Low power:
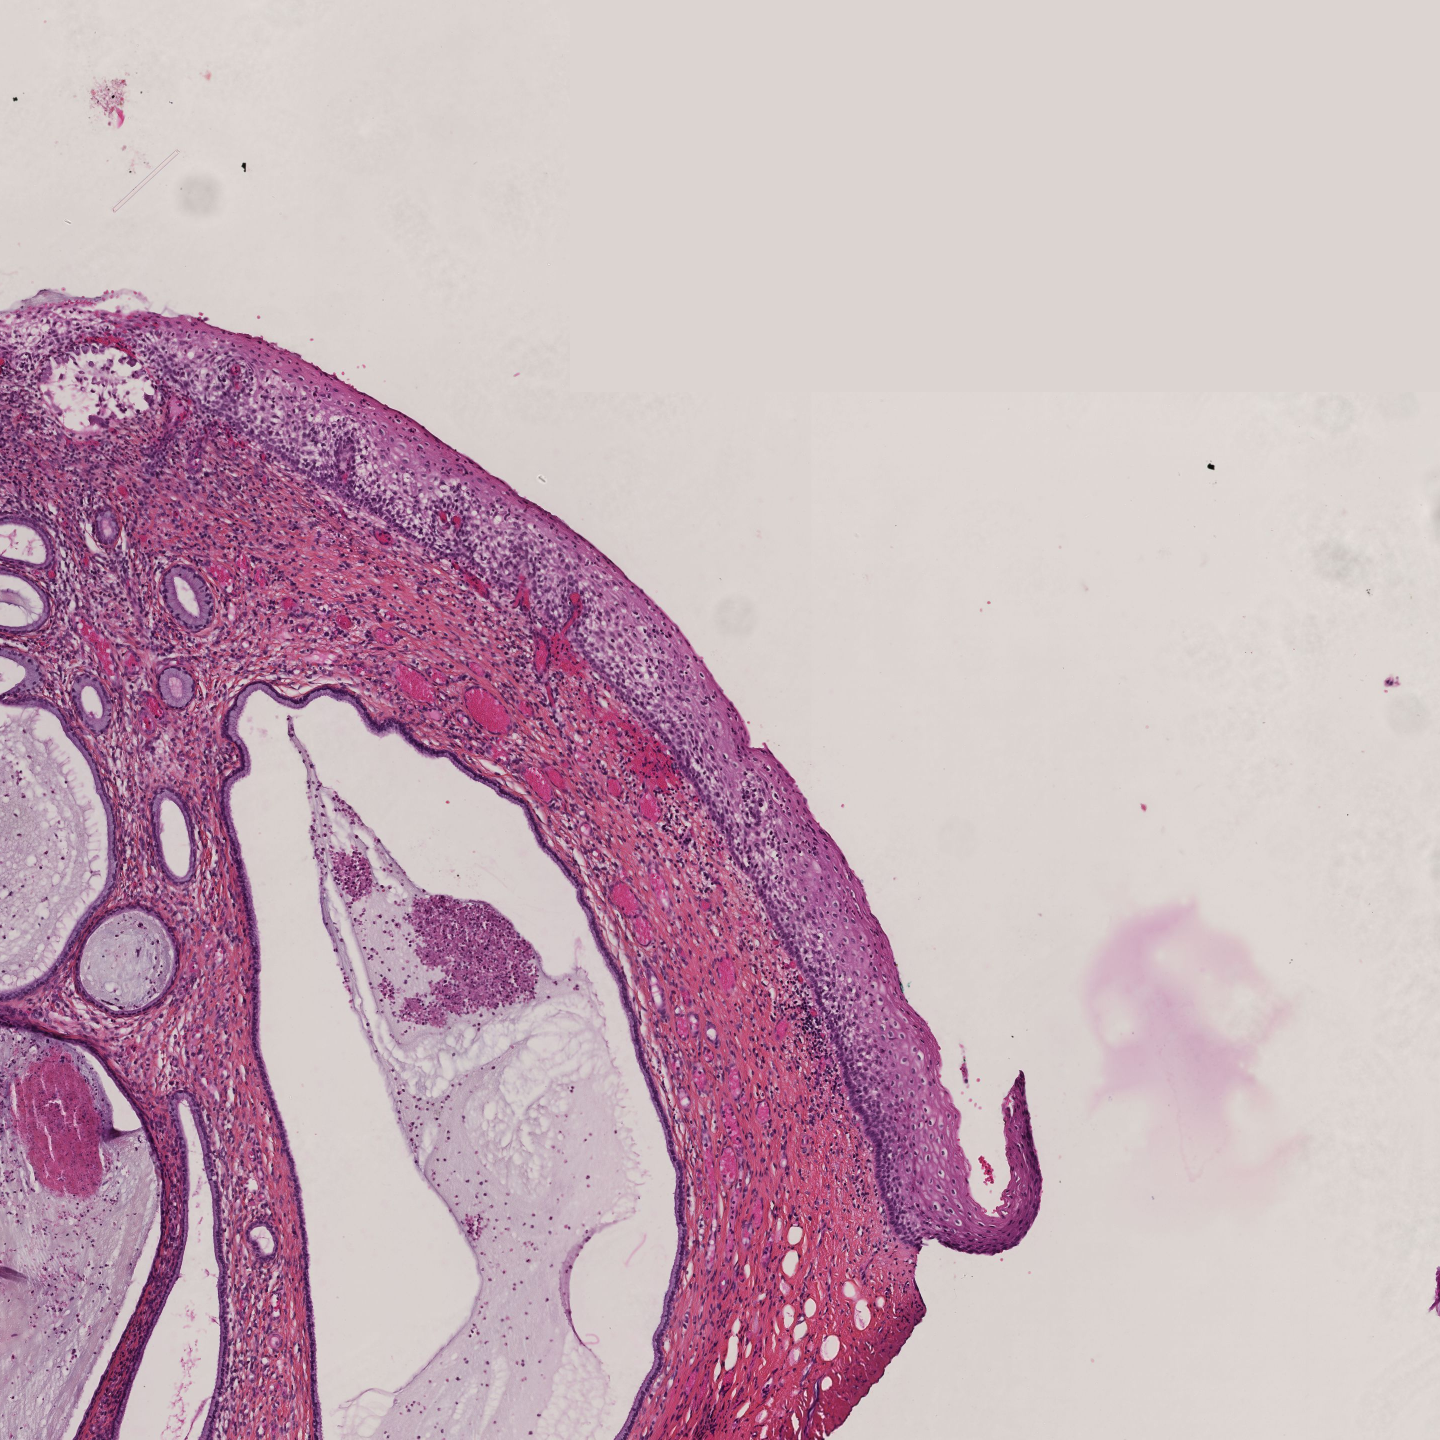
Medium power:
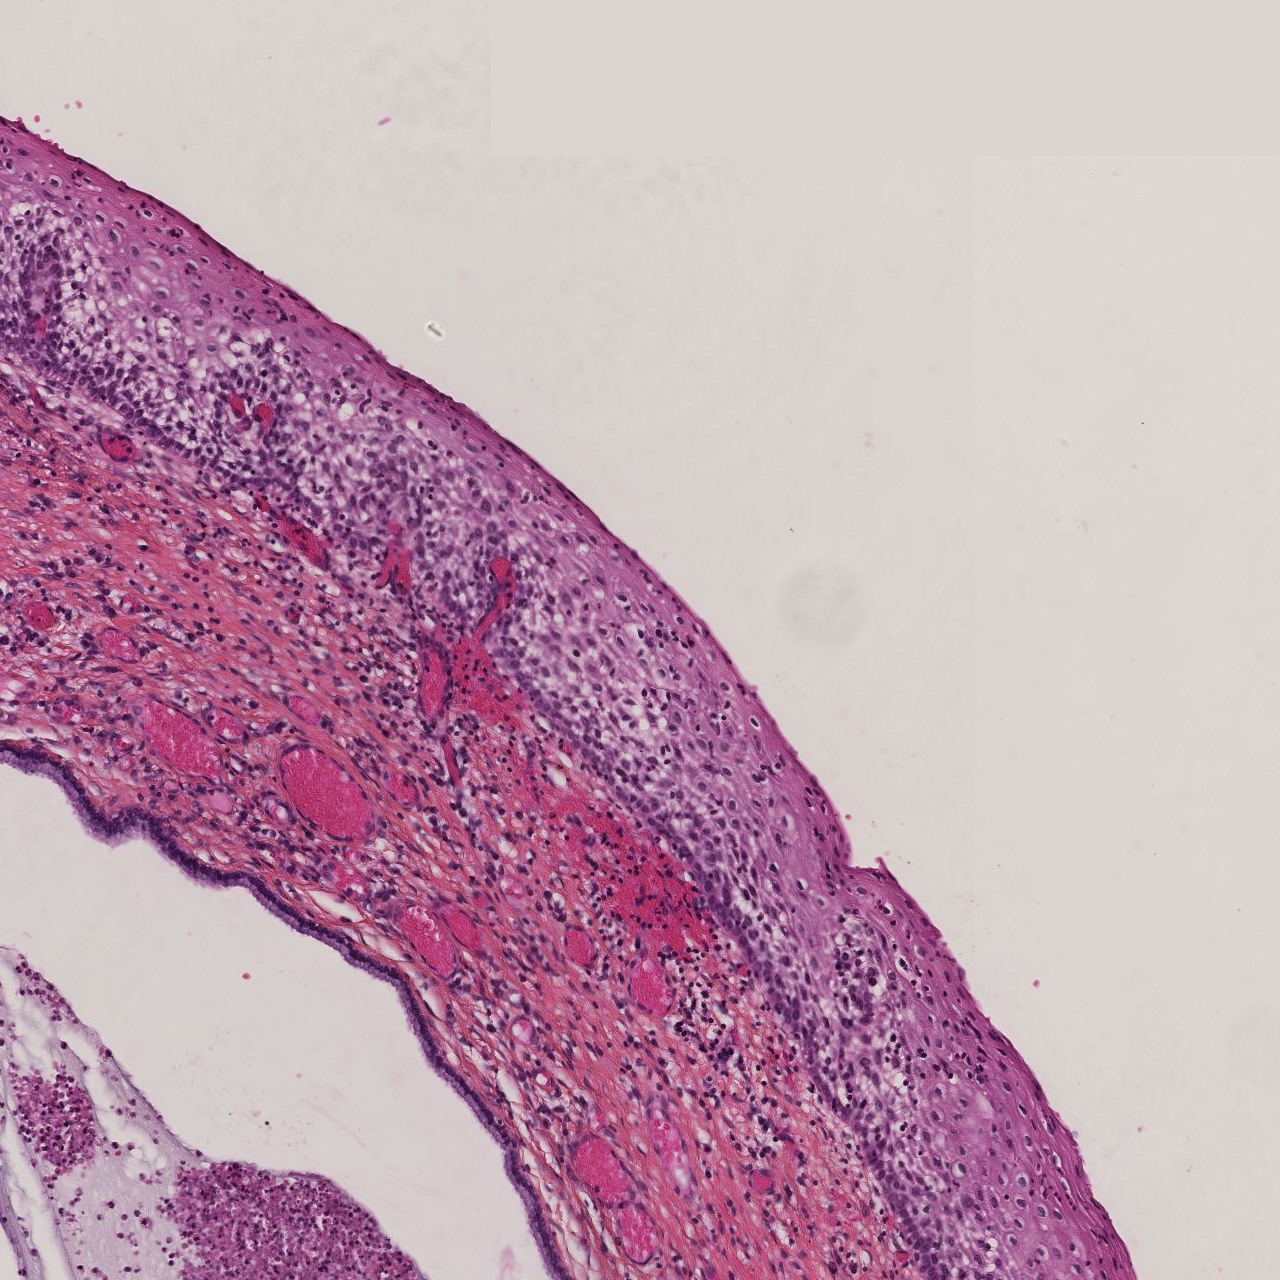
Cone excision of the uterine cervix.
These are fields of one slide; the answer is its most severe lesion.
Benign.